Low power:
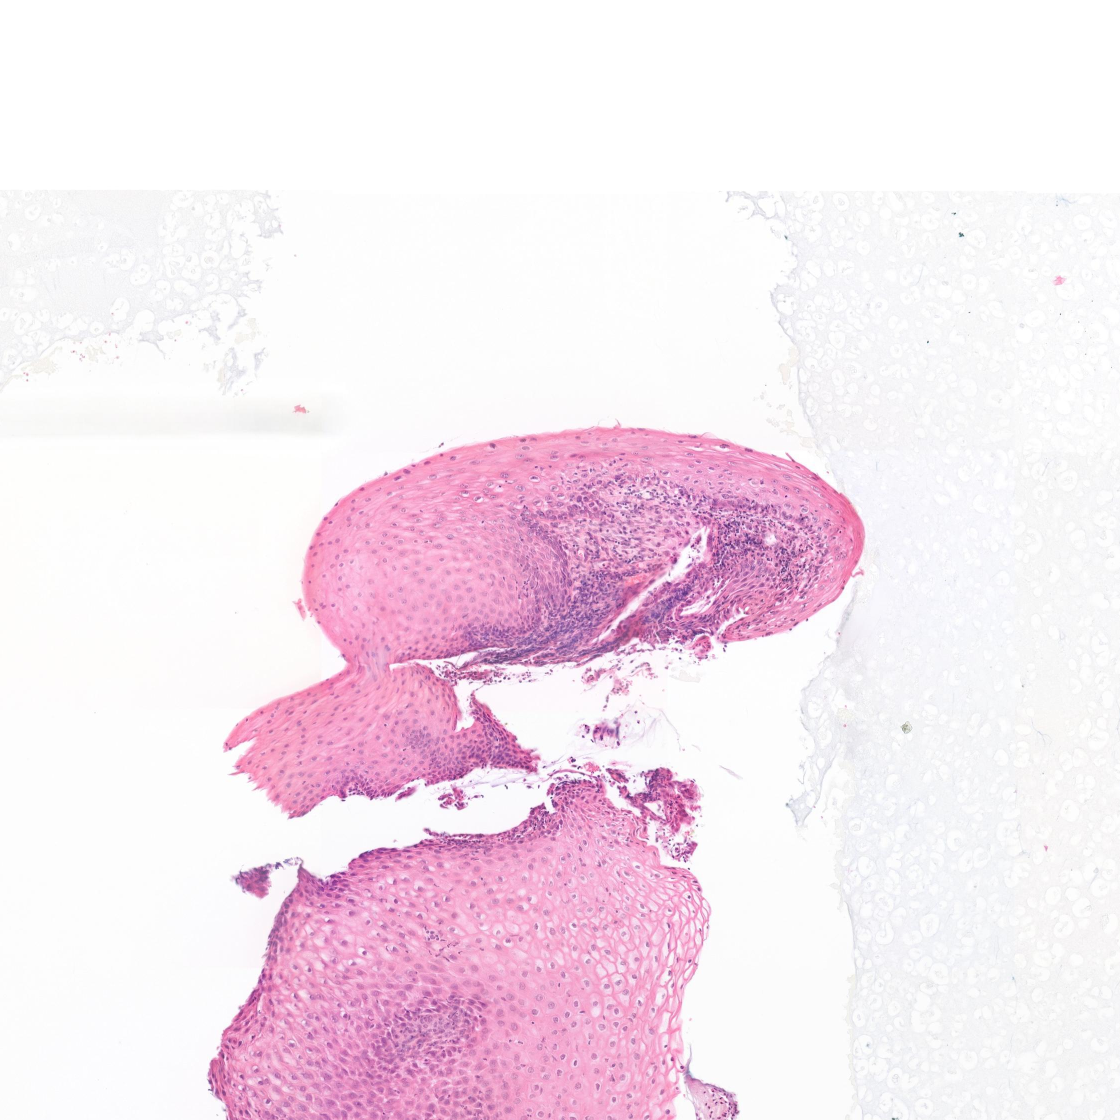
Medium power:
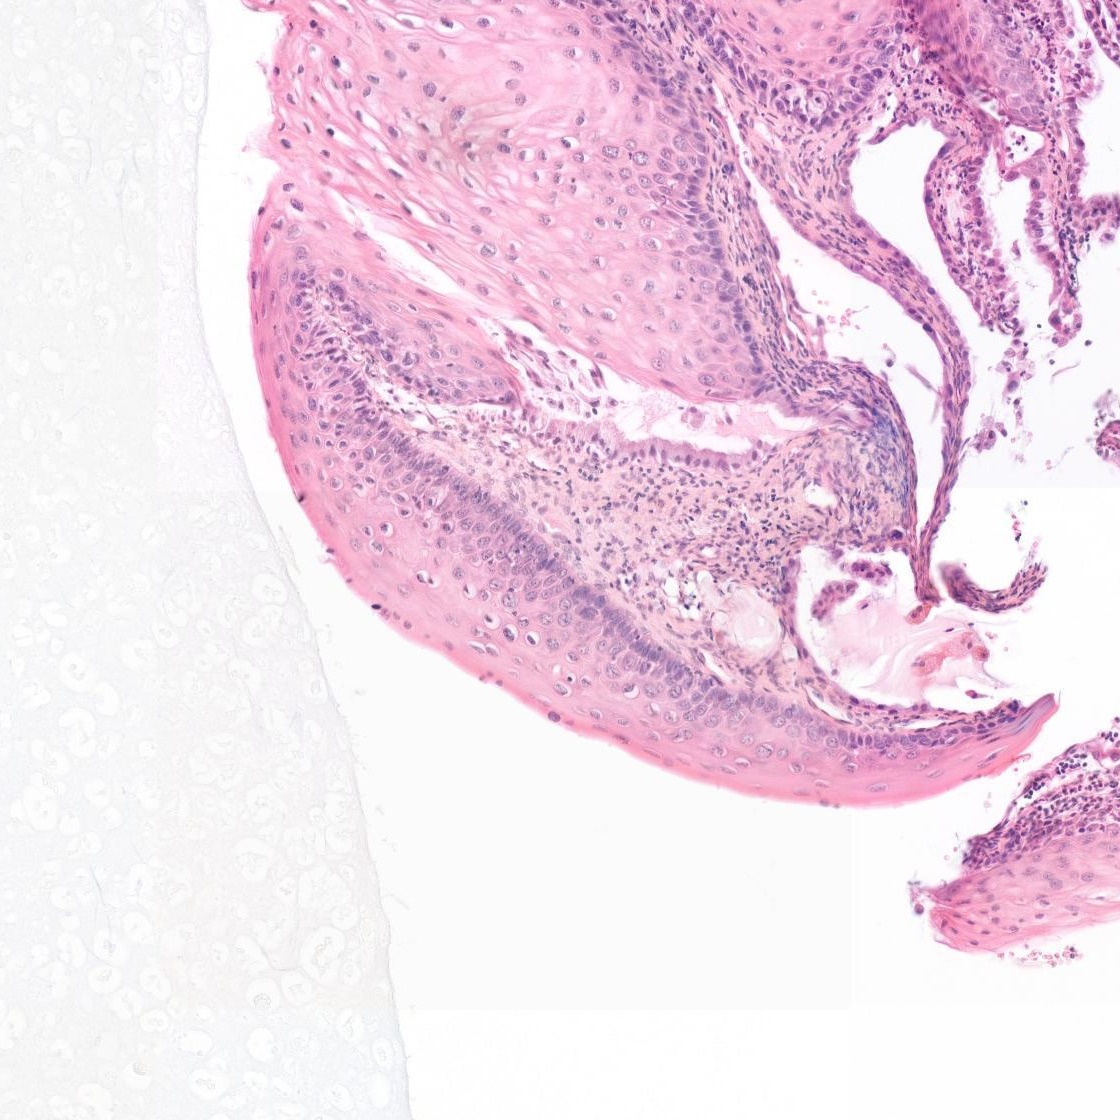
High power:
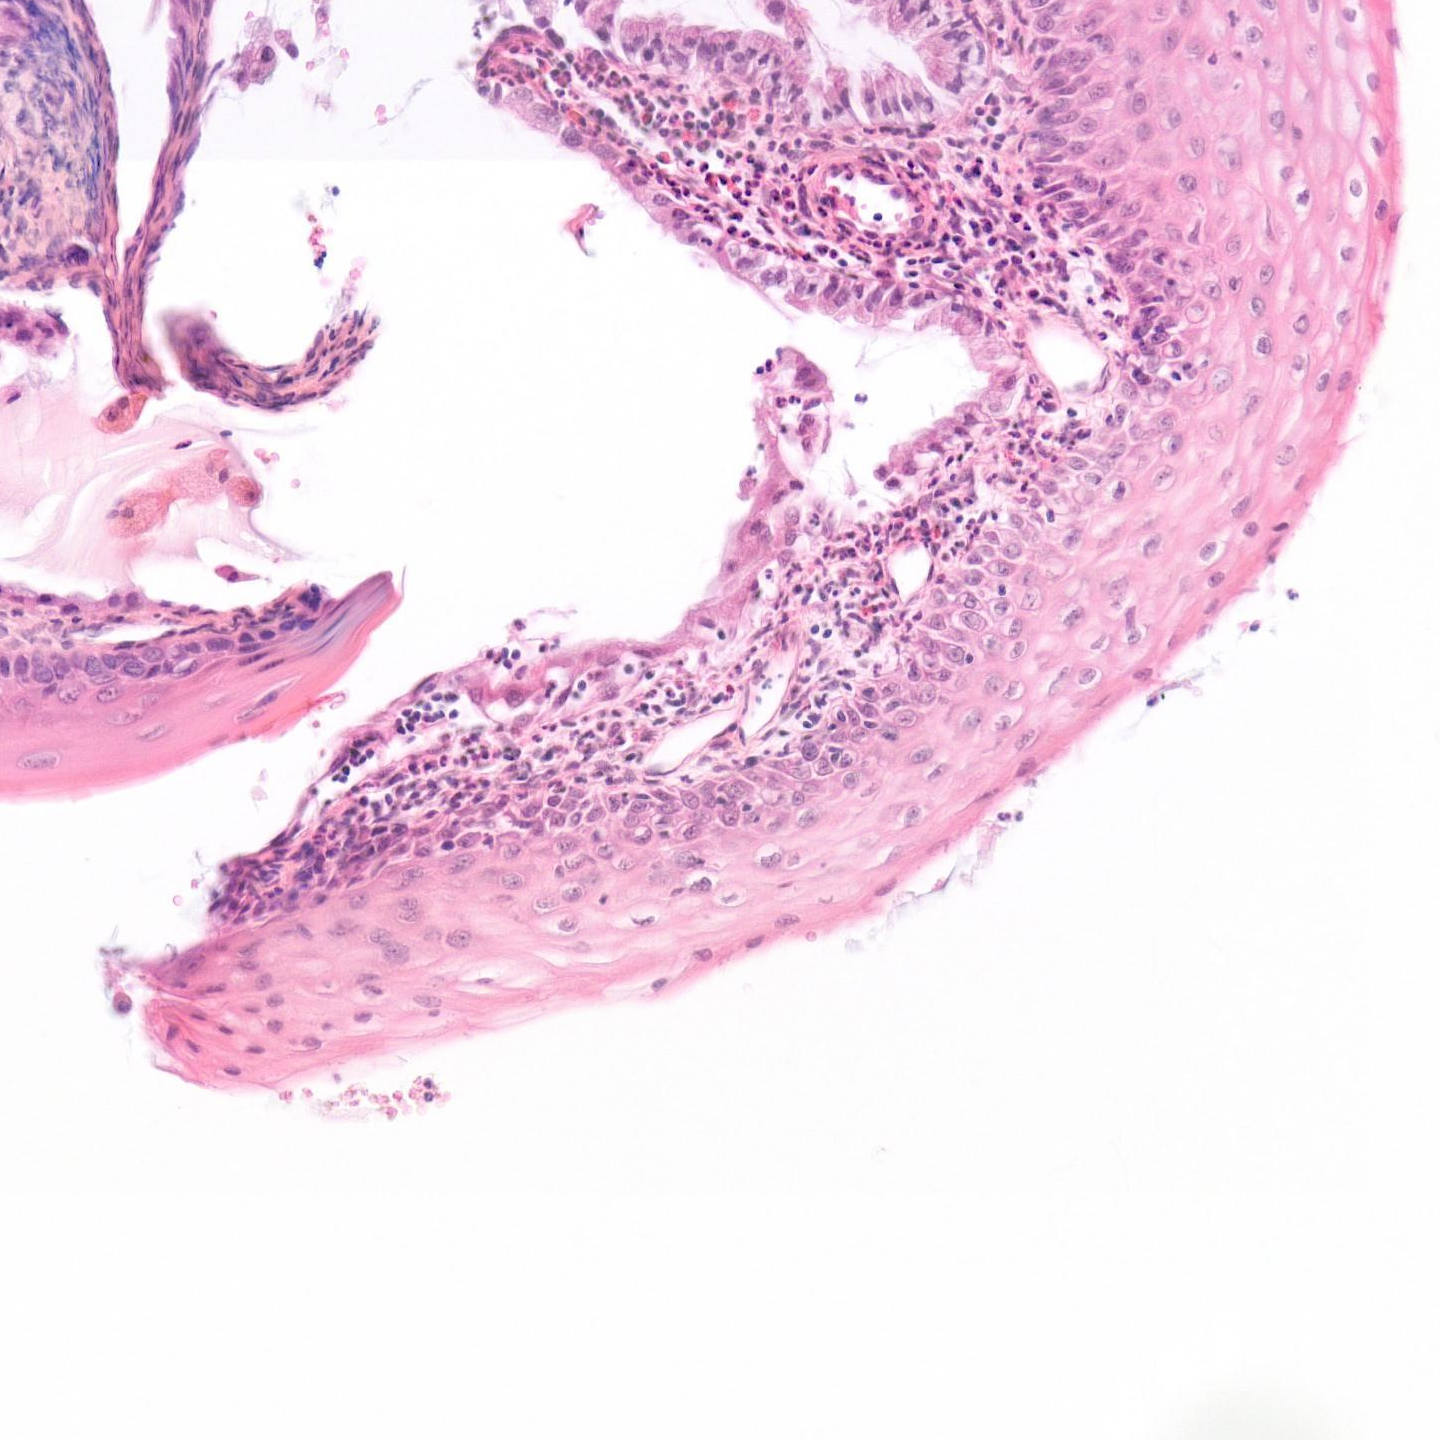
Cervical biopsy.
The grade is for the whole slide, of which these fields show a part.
Benign.